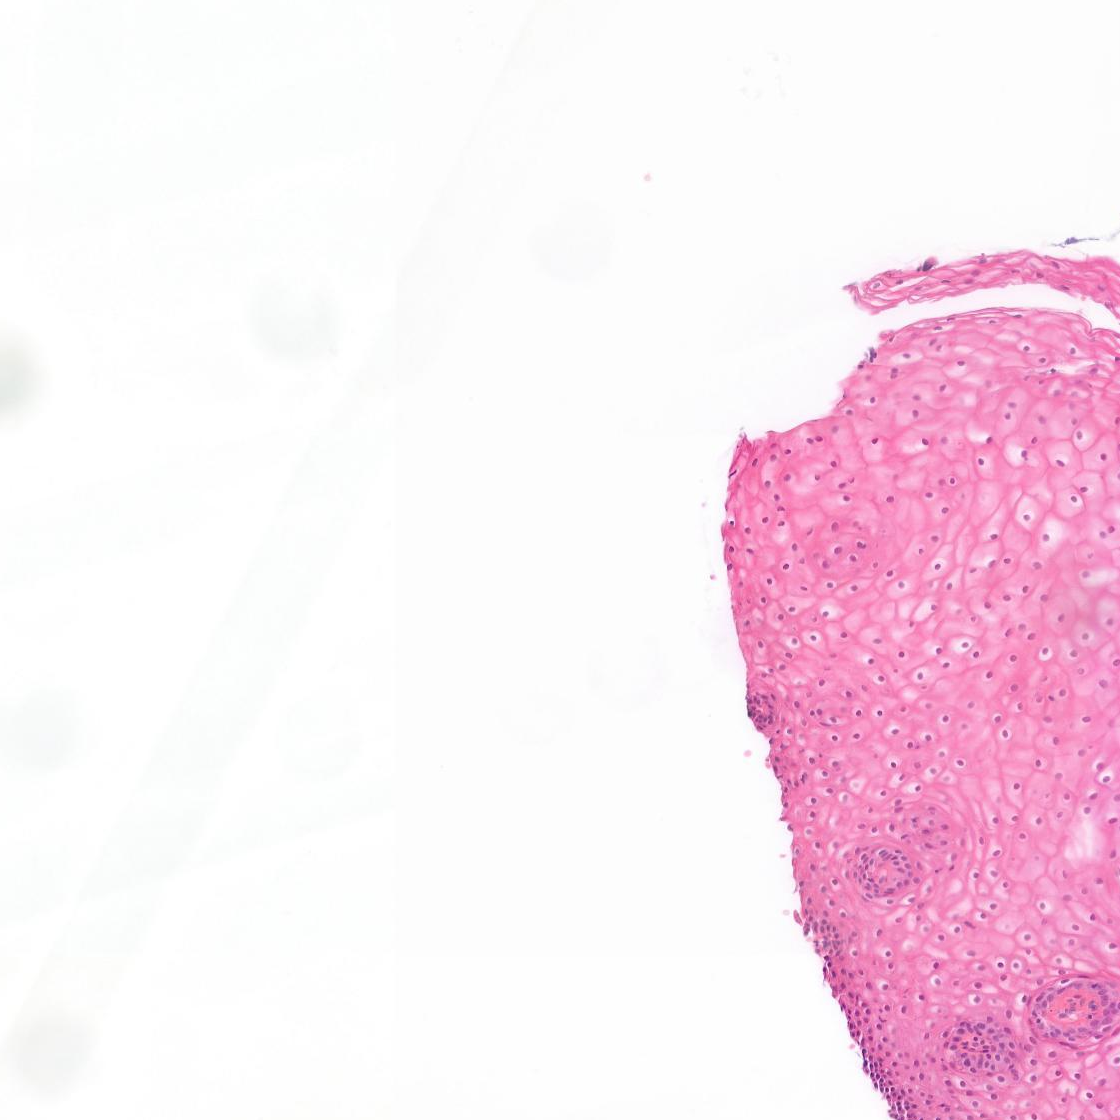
Cervical biopsy.
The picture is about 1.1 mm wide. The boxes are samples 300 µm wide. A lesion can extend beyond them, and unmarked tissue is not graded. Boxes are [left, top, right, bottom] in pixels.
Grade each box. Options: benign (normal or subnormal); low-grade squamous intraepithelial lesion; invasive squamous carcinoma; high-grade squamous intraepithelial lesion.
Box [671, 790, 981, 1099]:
Benign (normal or subnormal).
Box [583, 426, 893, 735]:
Benign (normal or subnormal).